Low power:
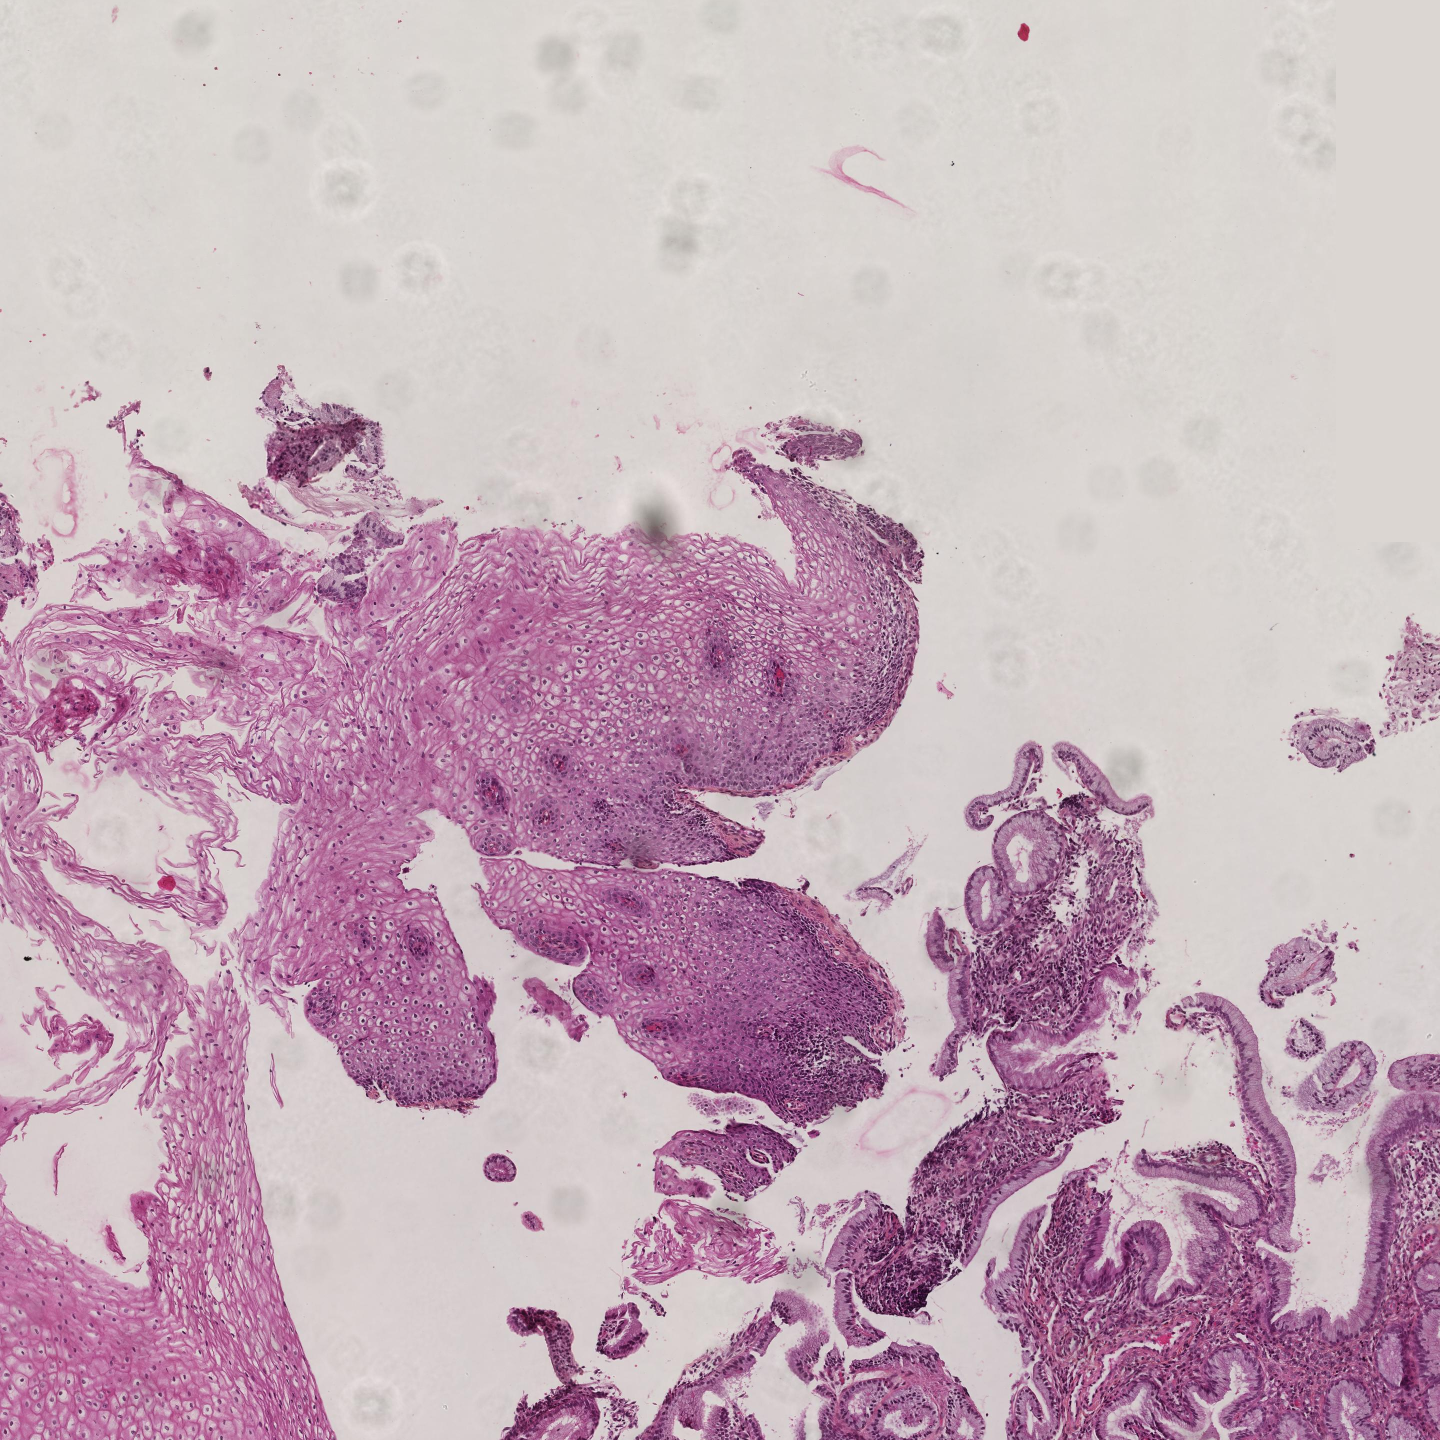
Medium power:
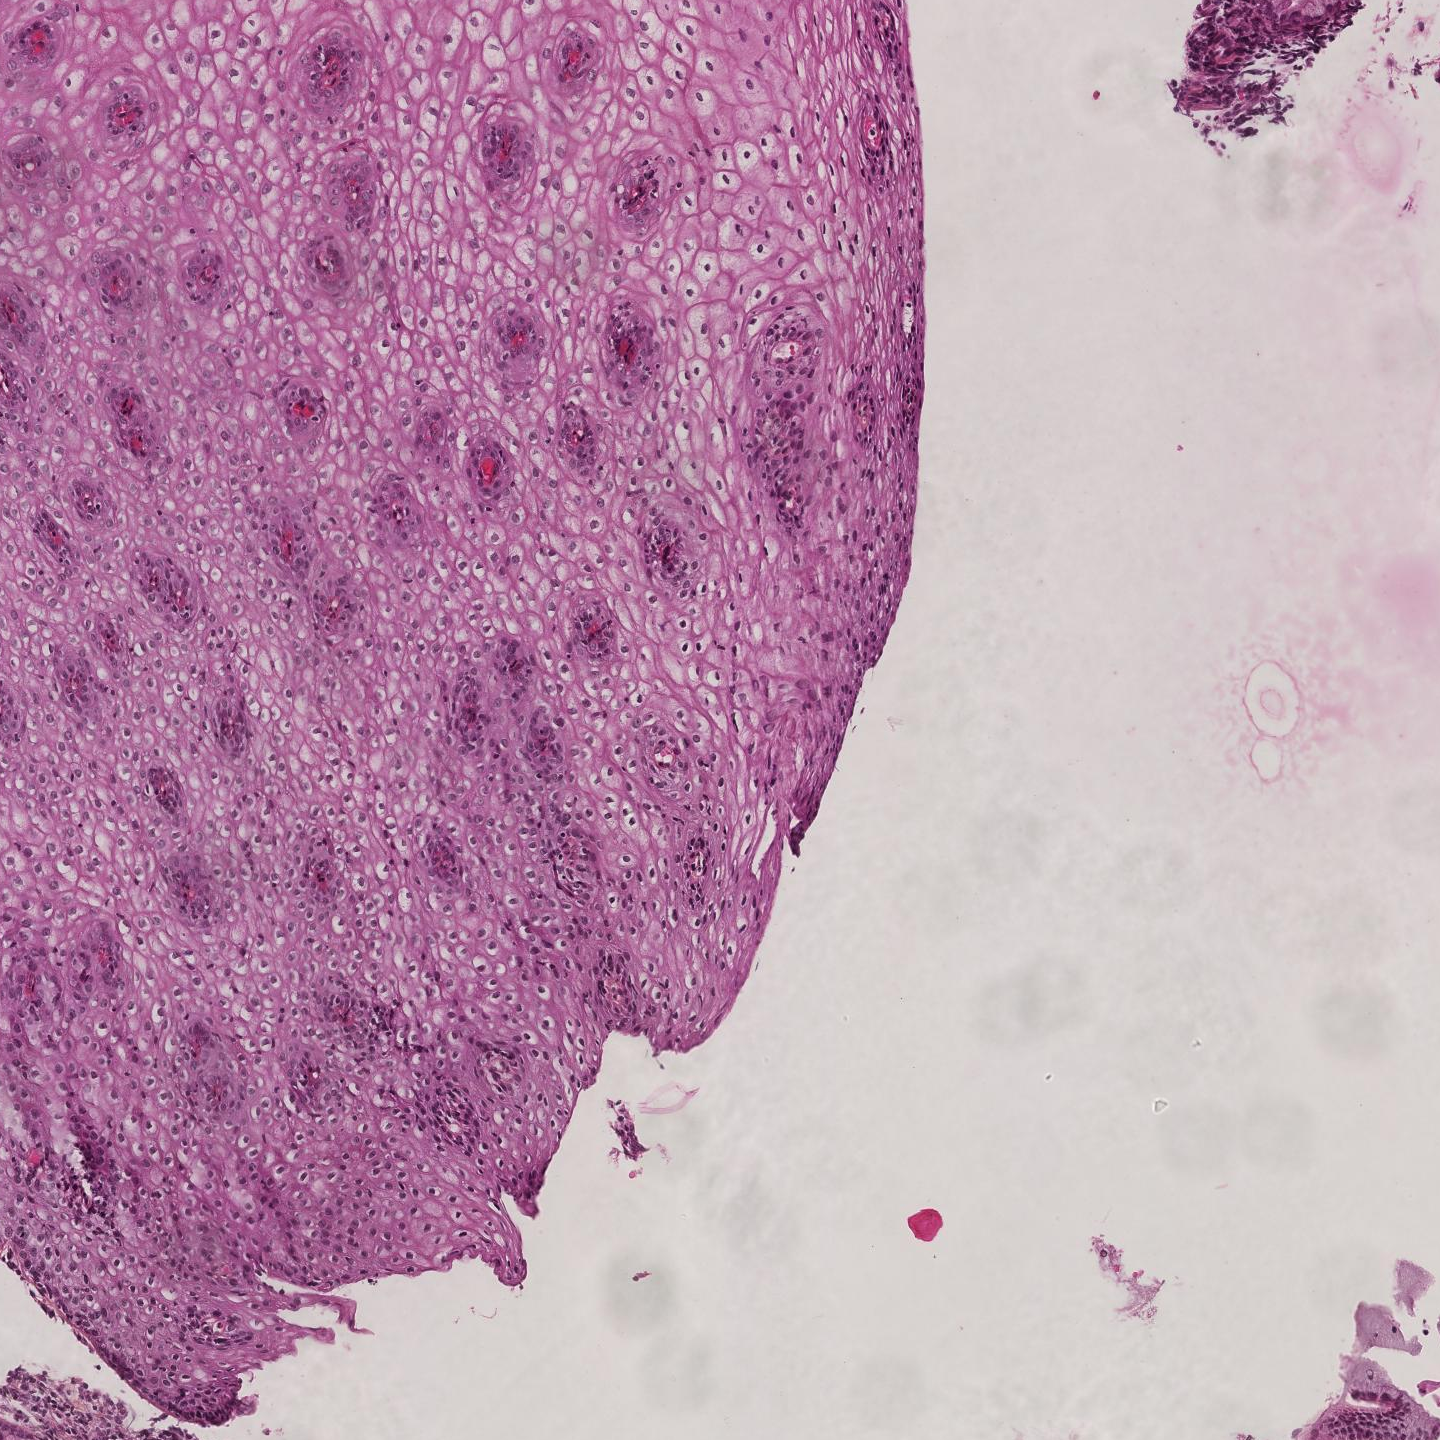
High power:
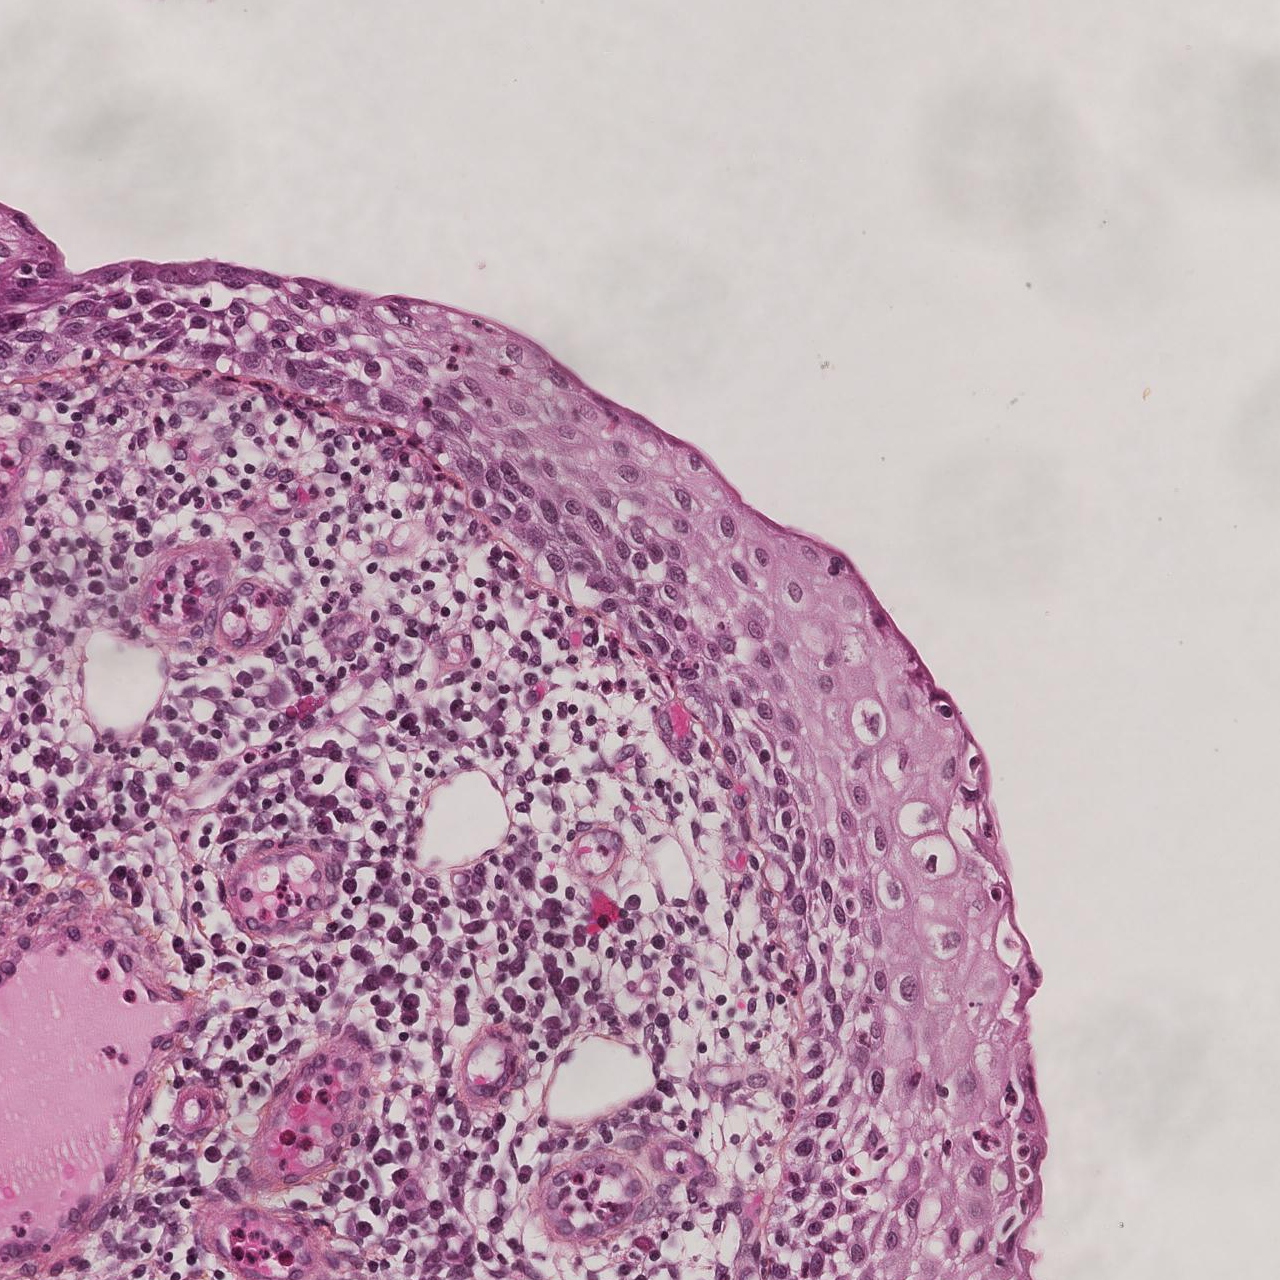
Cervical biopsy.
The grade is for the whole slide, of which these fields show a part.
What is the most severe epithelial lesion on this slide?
Slide grade: benign.